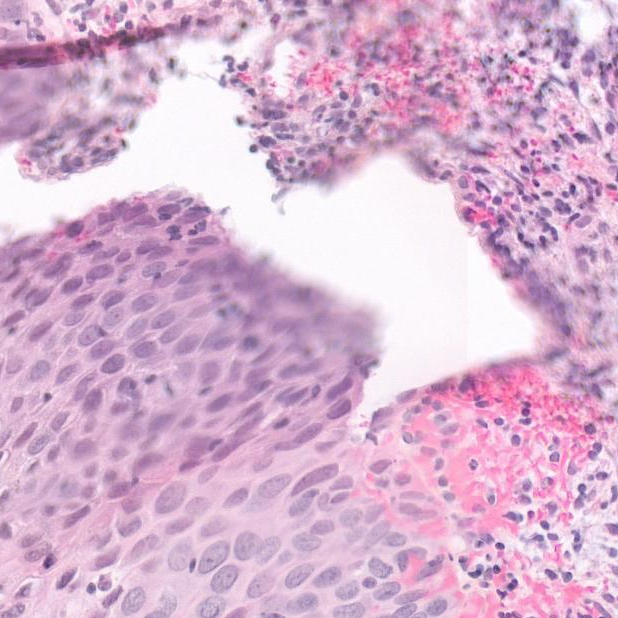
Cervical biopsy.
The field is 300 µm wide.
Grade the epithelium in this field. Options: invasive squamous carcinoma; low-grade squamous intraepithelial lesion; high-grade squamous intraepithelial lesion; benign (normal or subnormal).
High-grade squamous intraepithelial lesion.